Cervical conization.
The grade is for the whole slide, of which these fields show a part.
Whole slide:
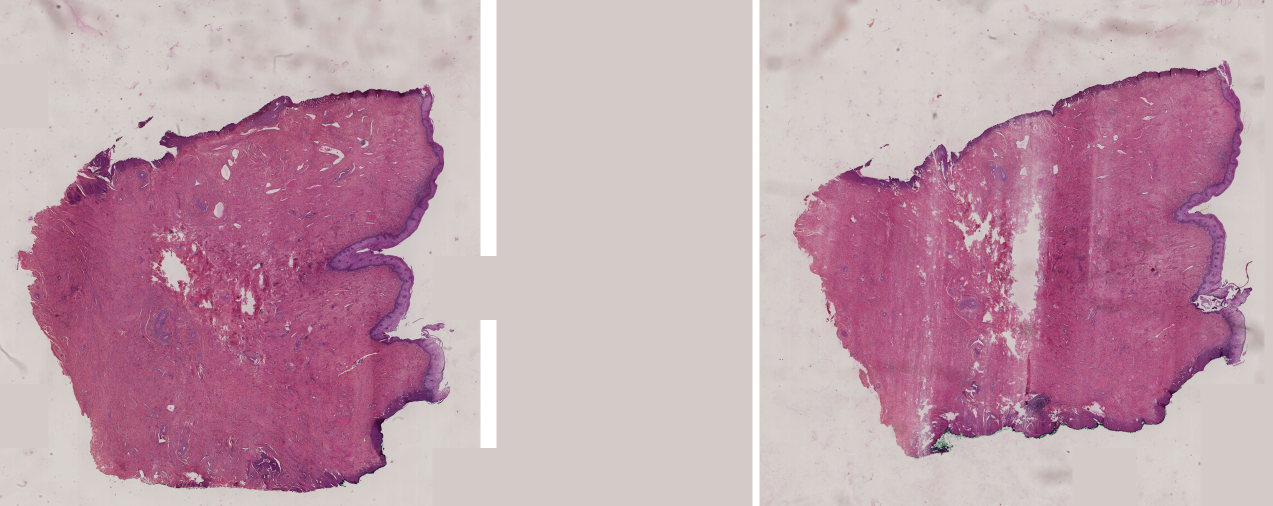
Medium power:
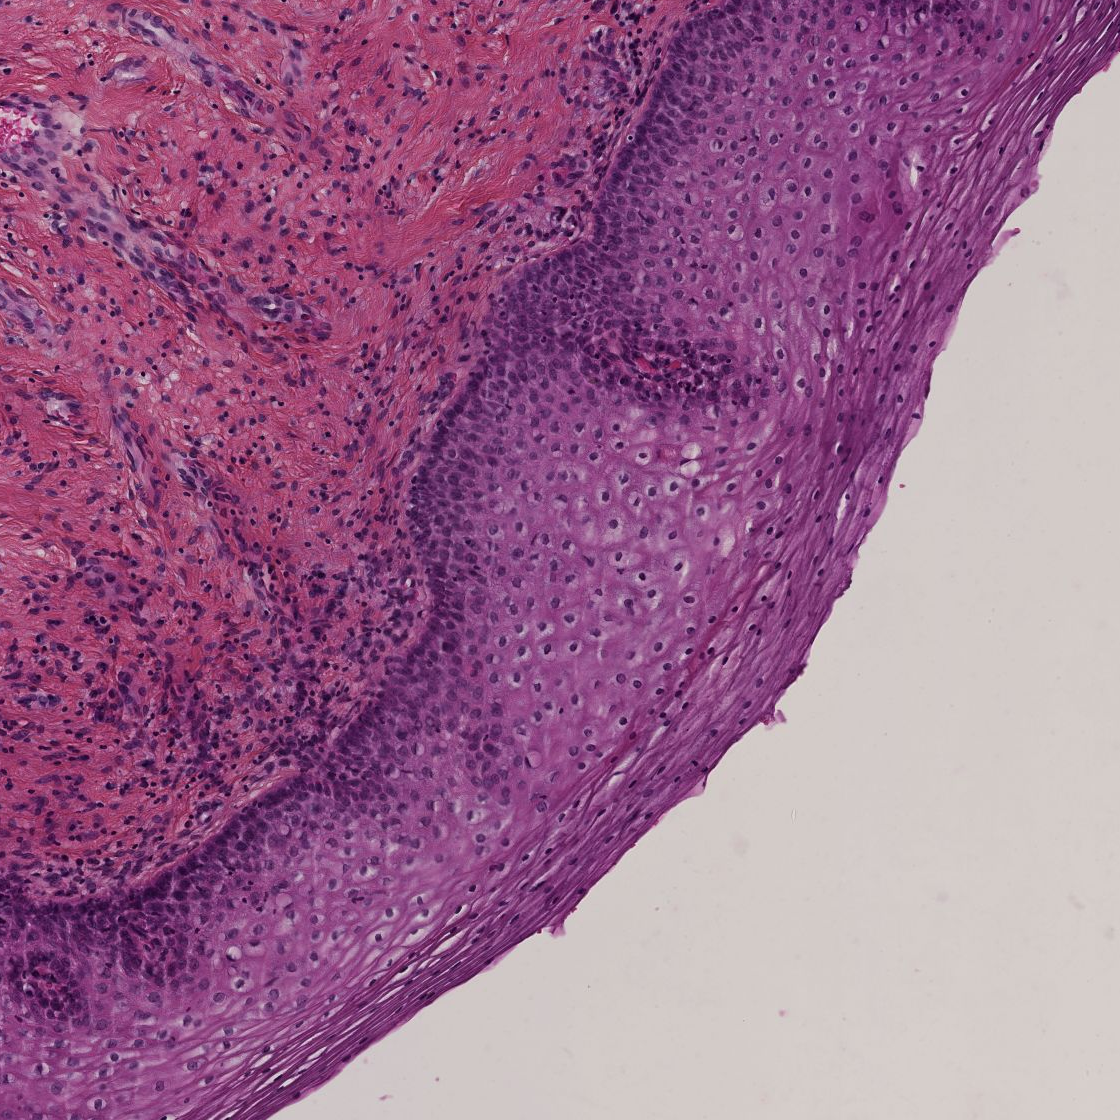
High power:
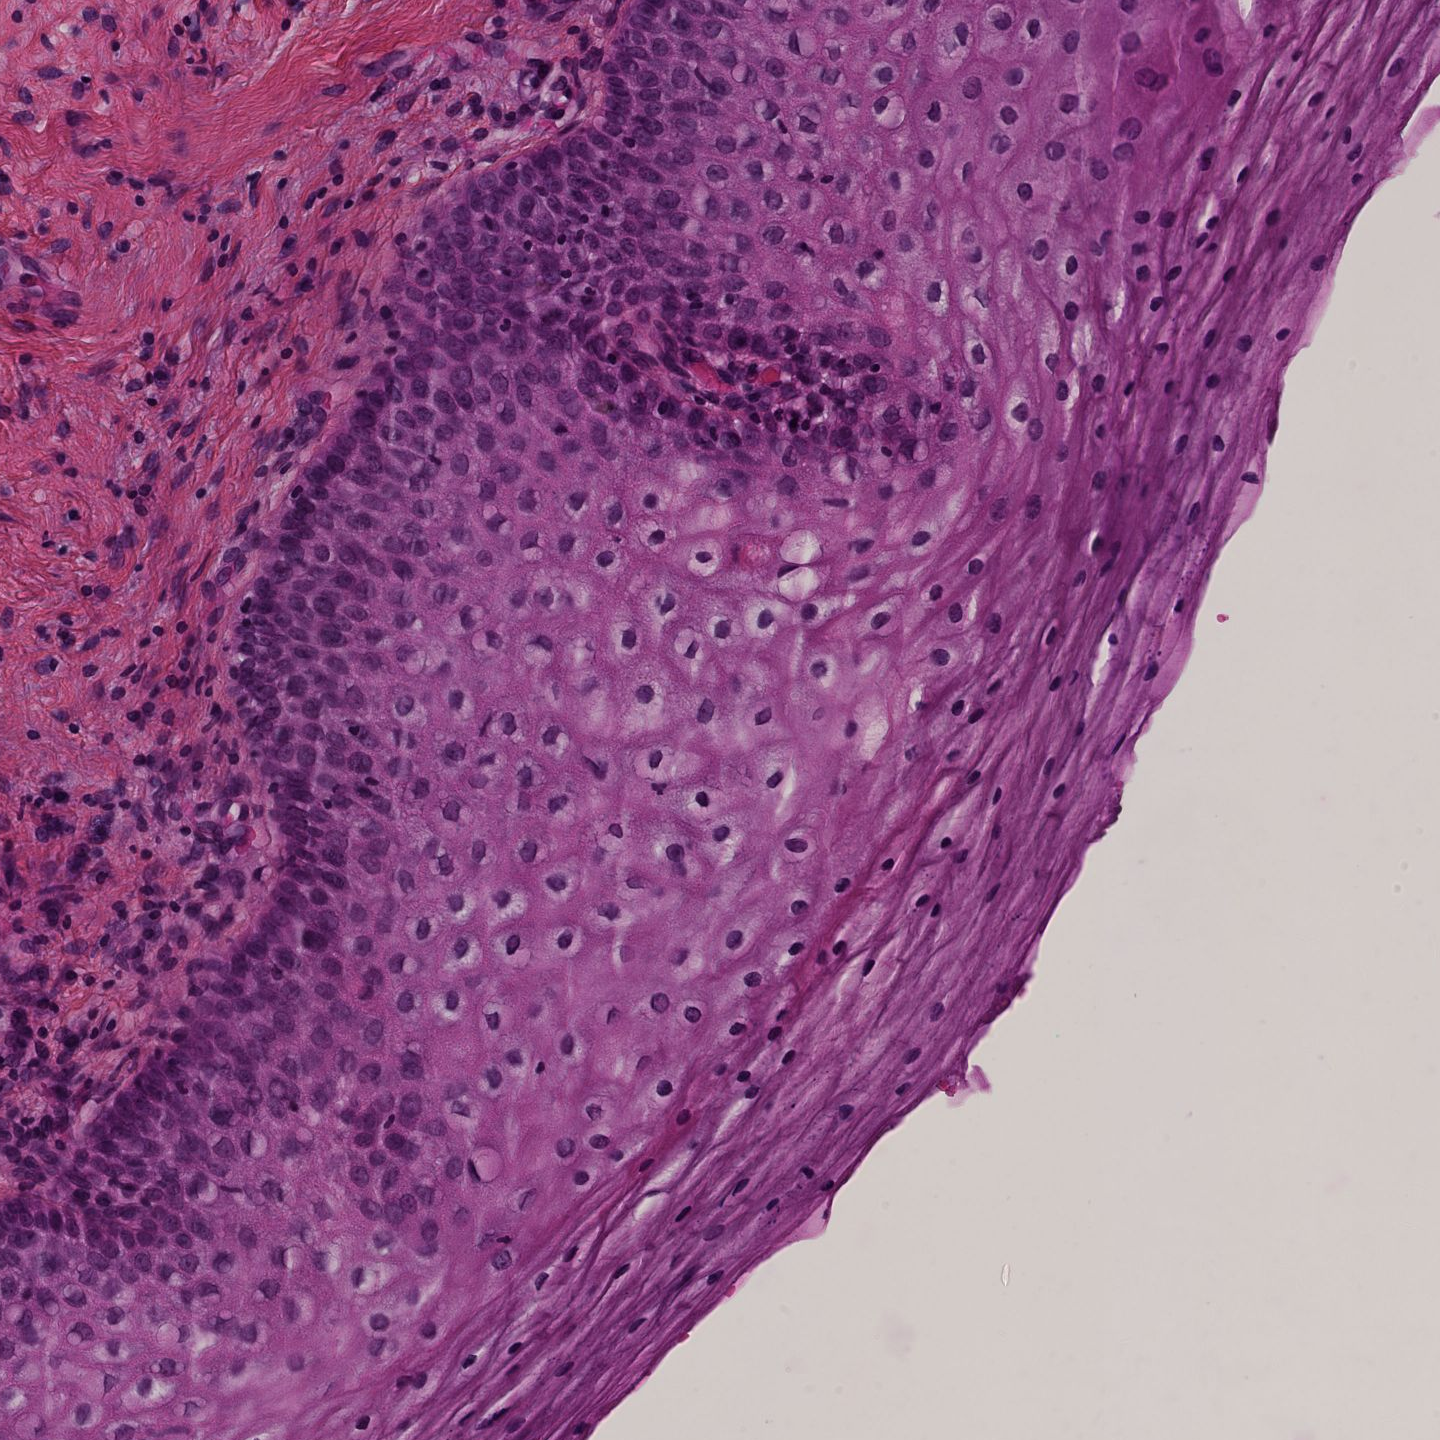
Slide grade: benign (normal or subnormal).